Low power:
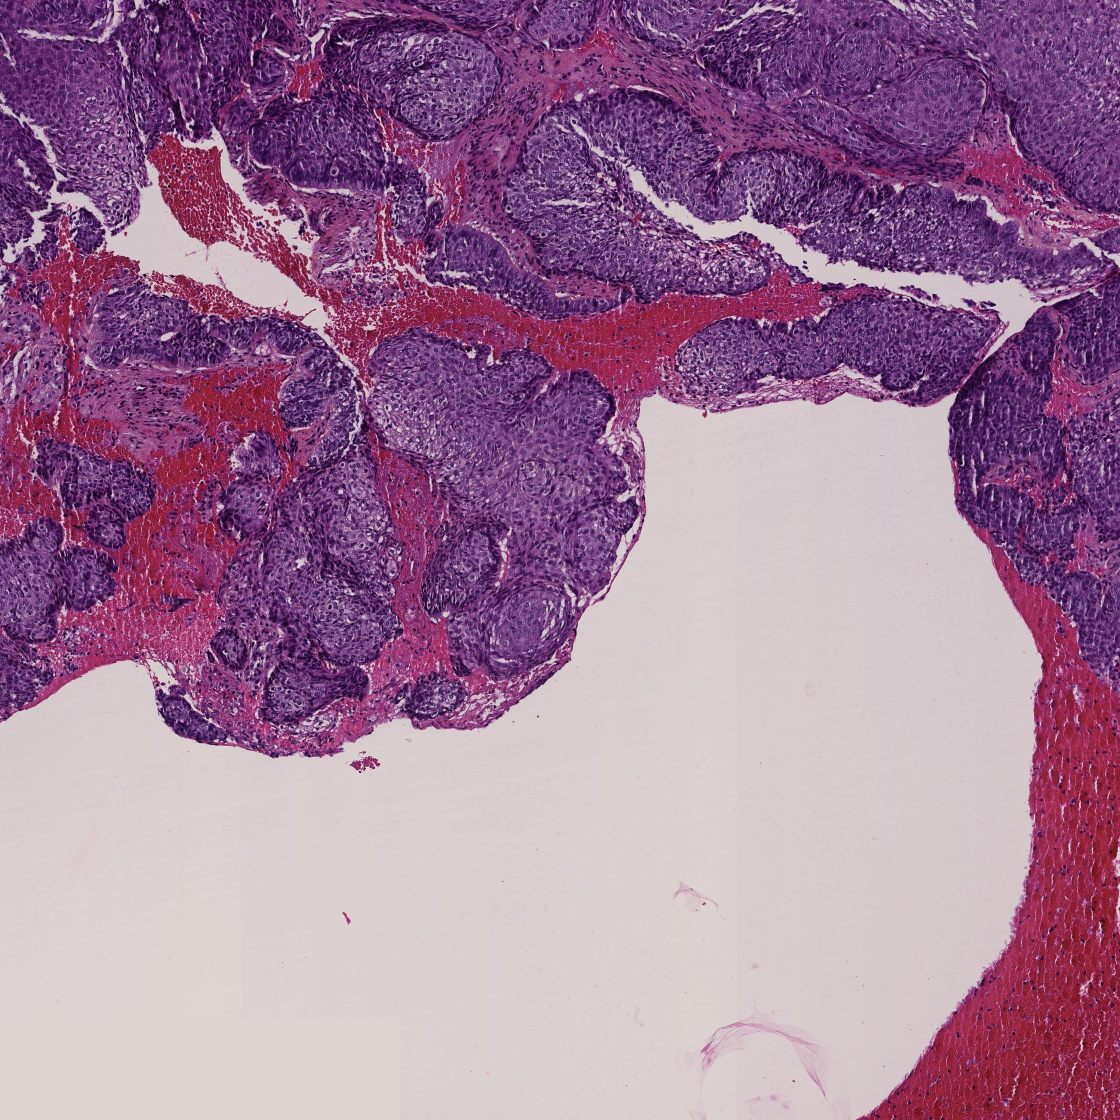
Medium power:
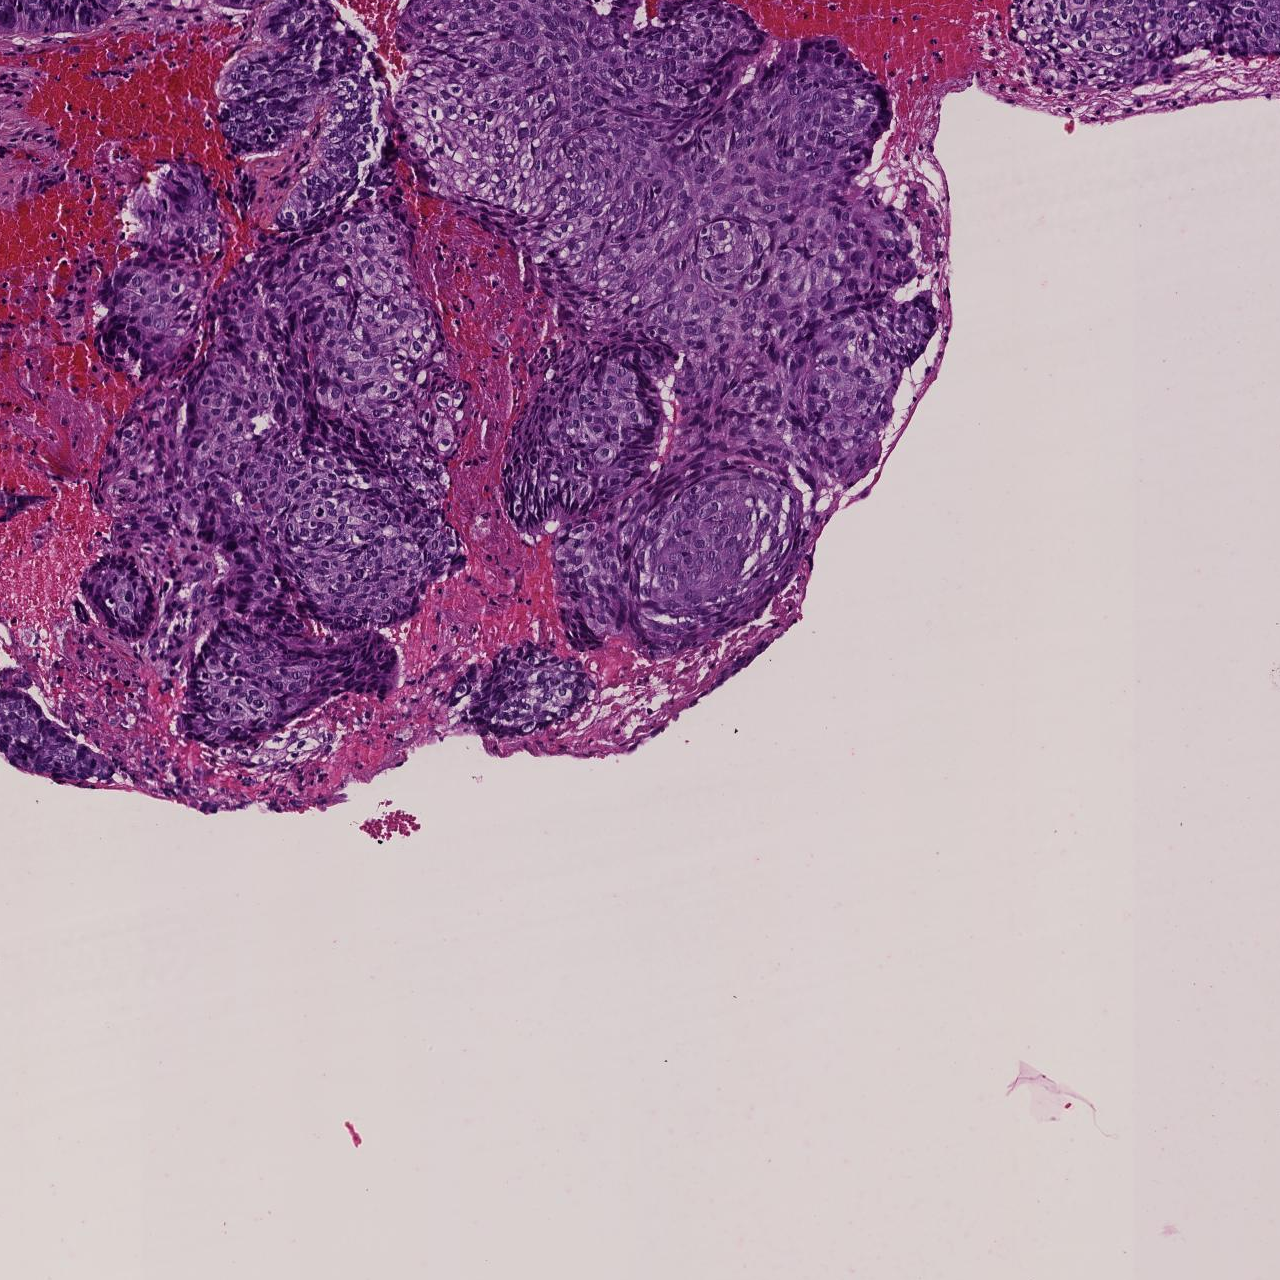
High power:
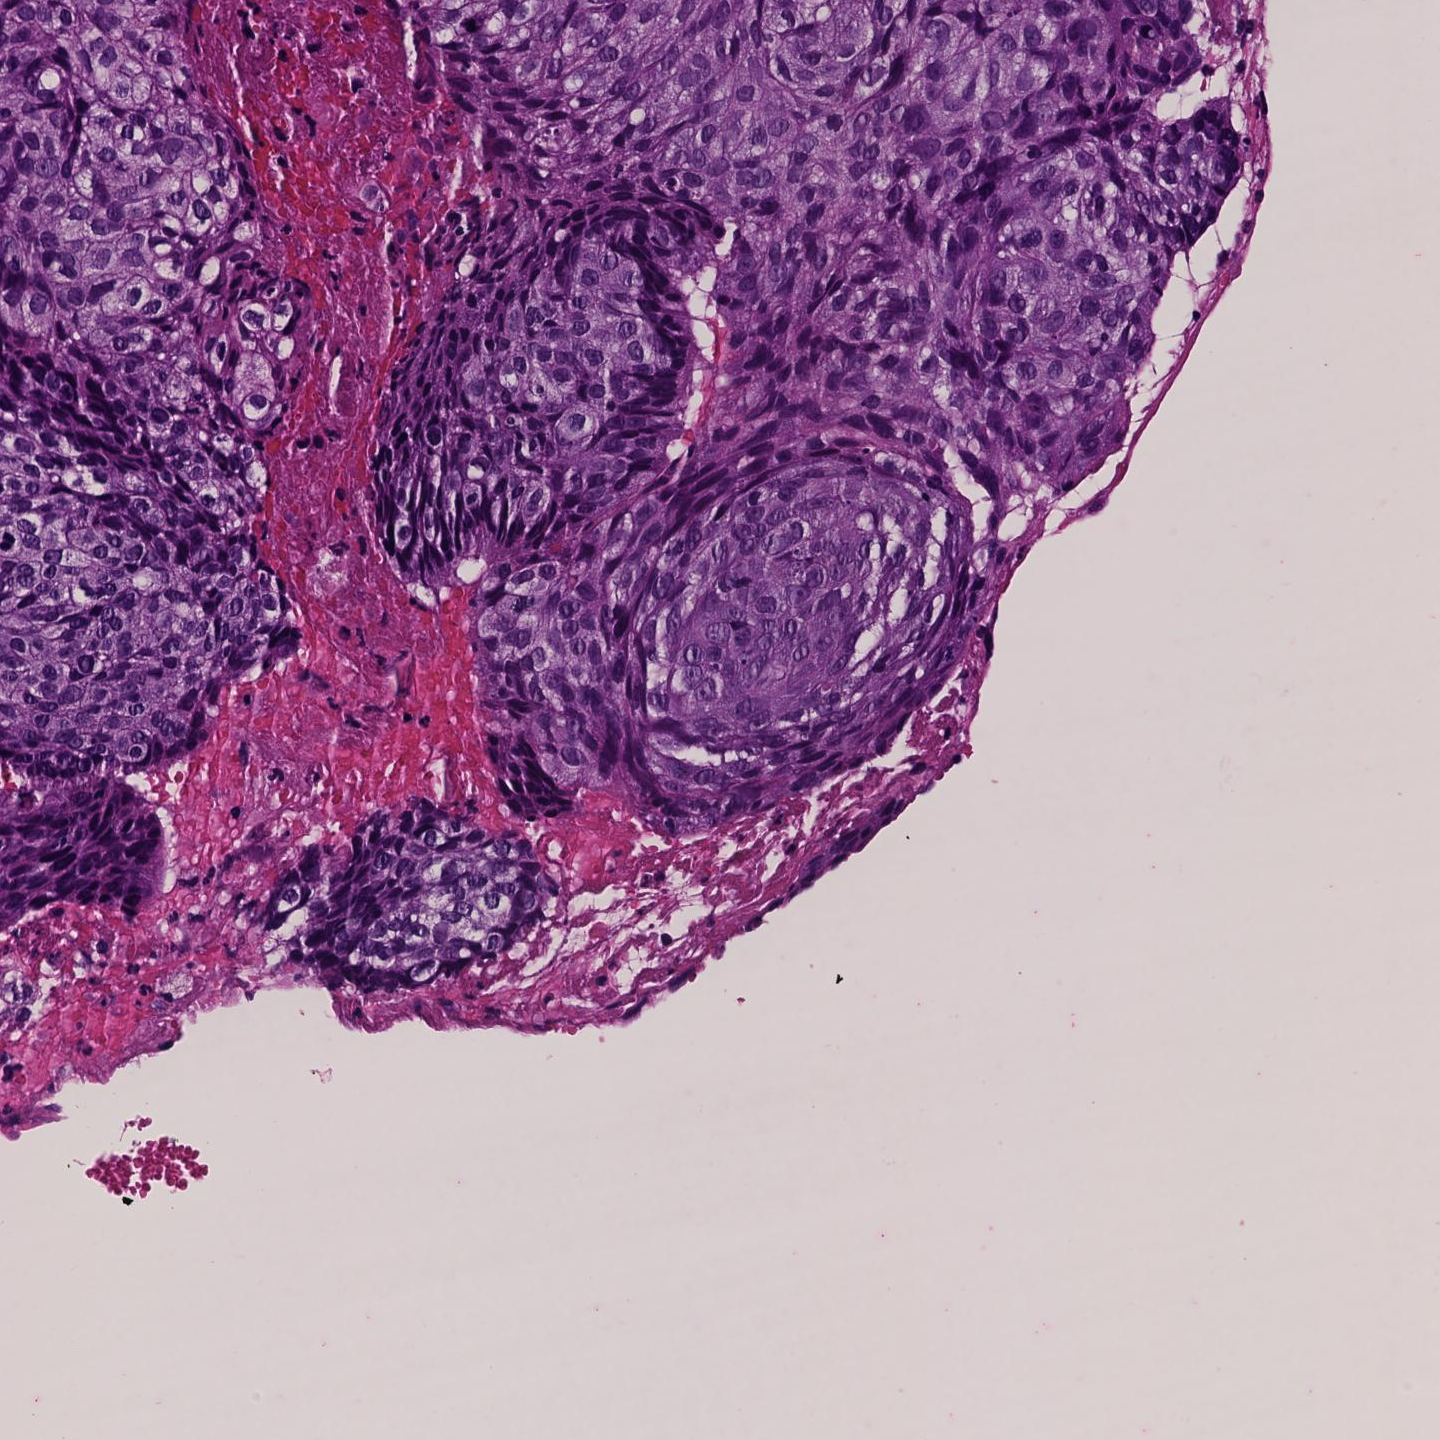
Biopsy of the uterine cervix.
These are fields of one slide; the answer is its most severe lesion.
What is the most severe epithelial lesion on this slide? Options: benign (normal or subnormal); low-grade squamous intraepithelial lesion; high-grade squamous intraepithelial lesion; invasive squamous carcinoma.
Invasive squamous carcinoma.